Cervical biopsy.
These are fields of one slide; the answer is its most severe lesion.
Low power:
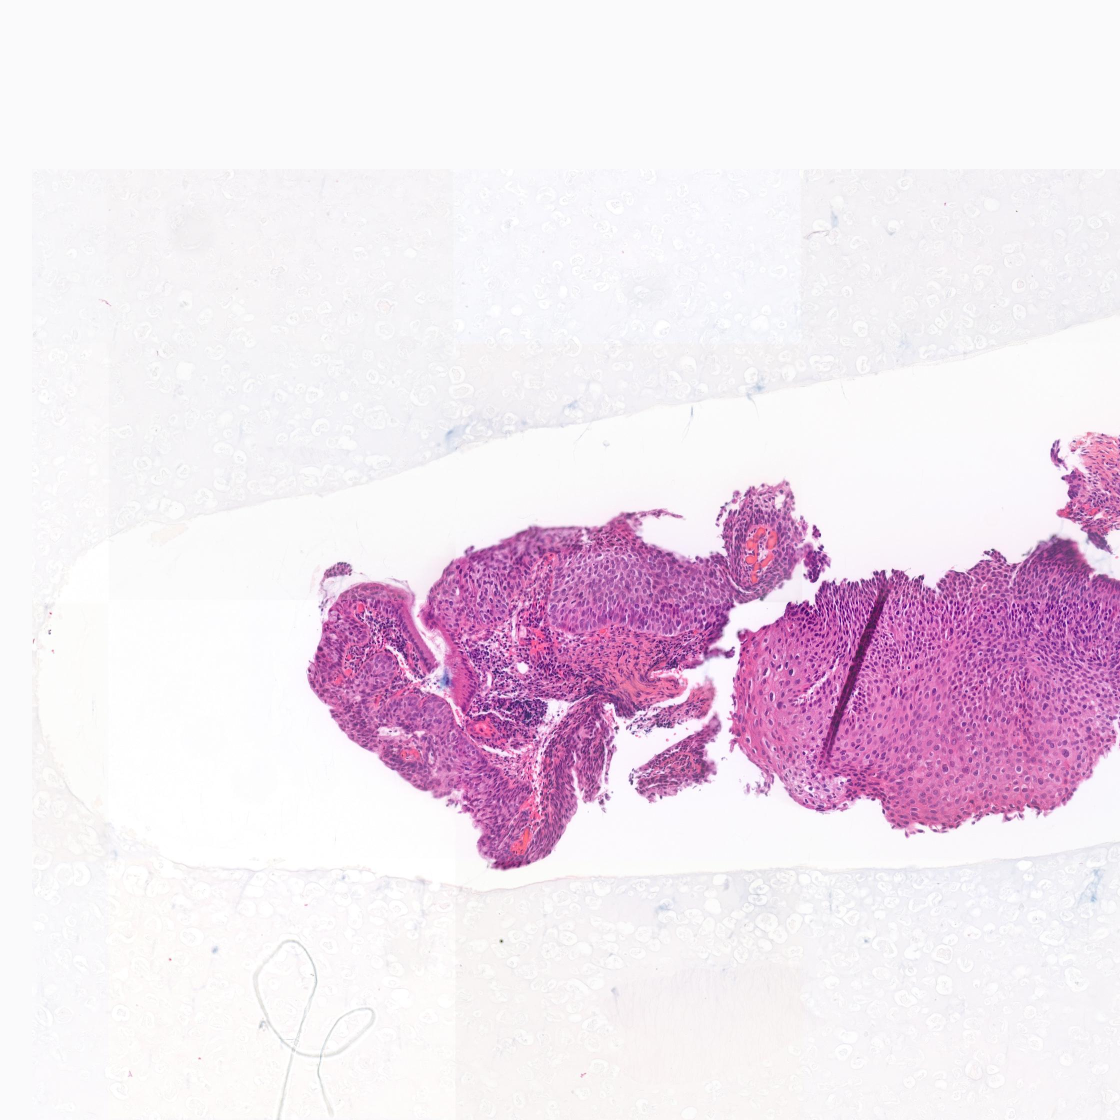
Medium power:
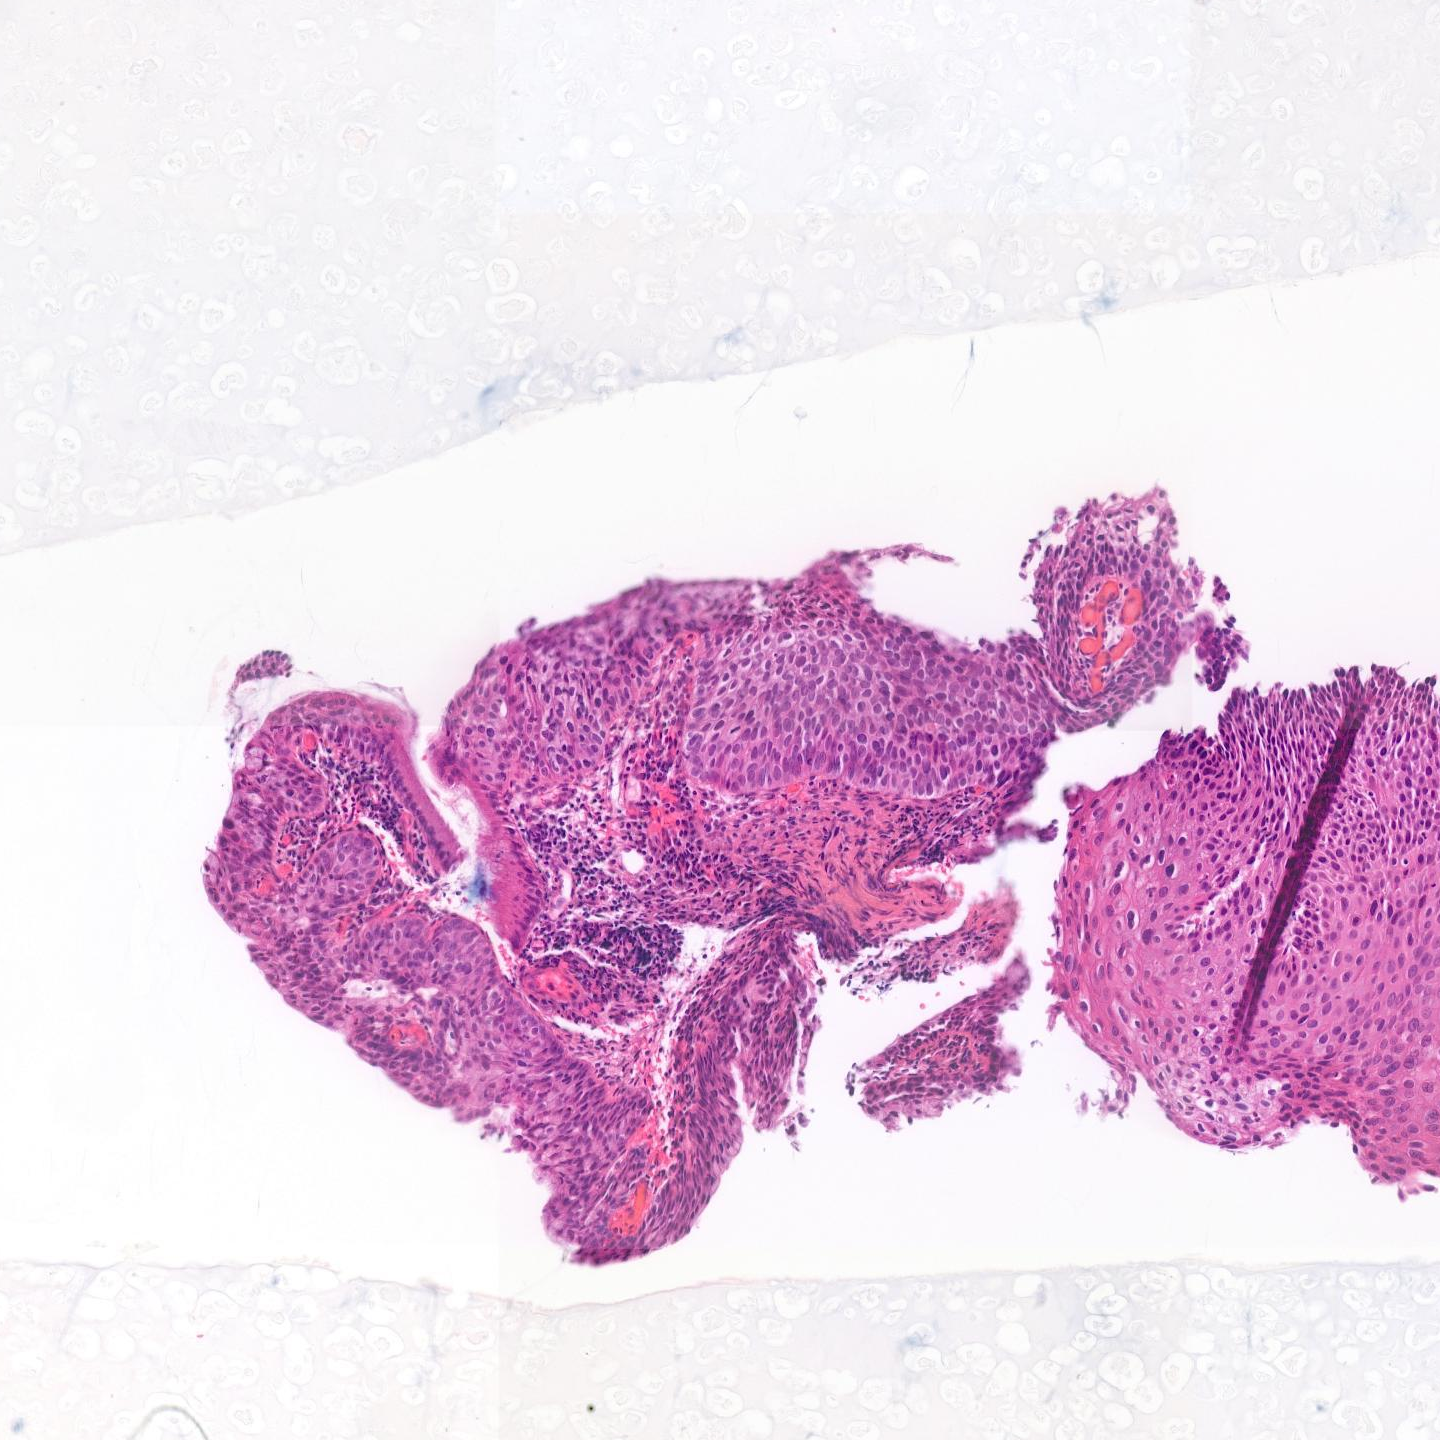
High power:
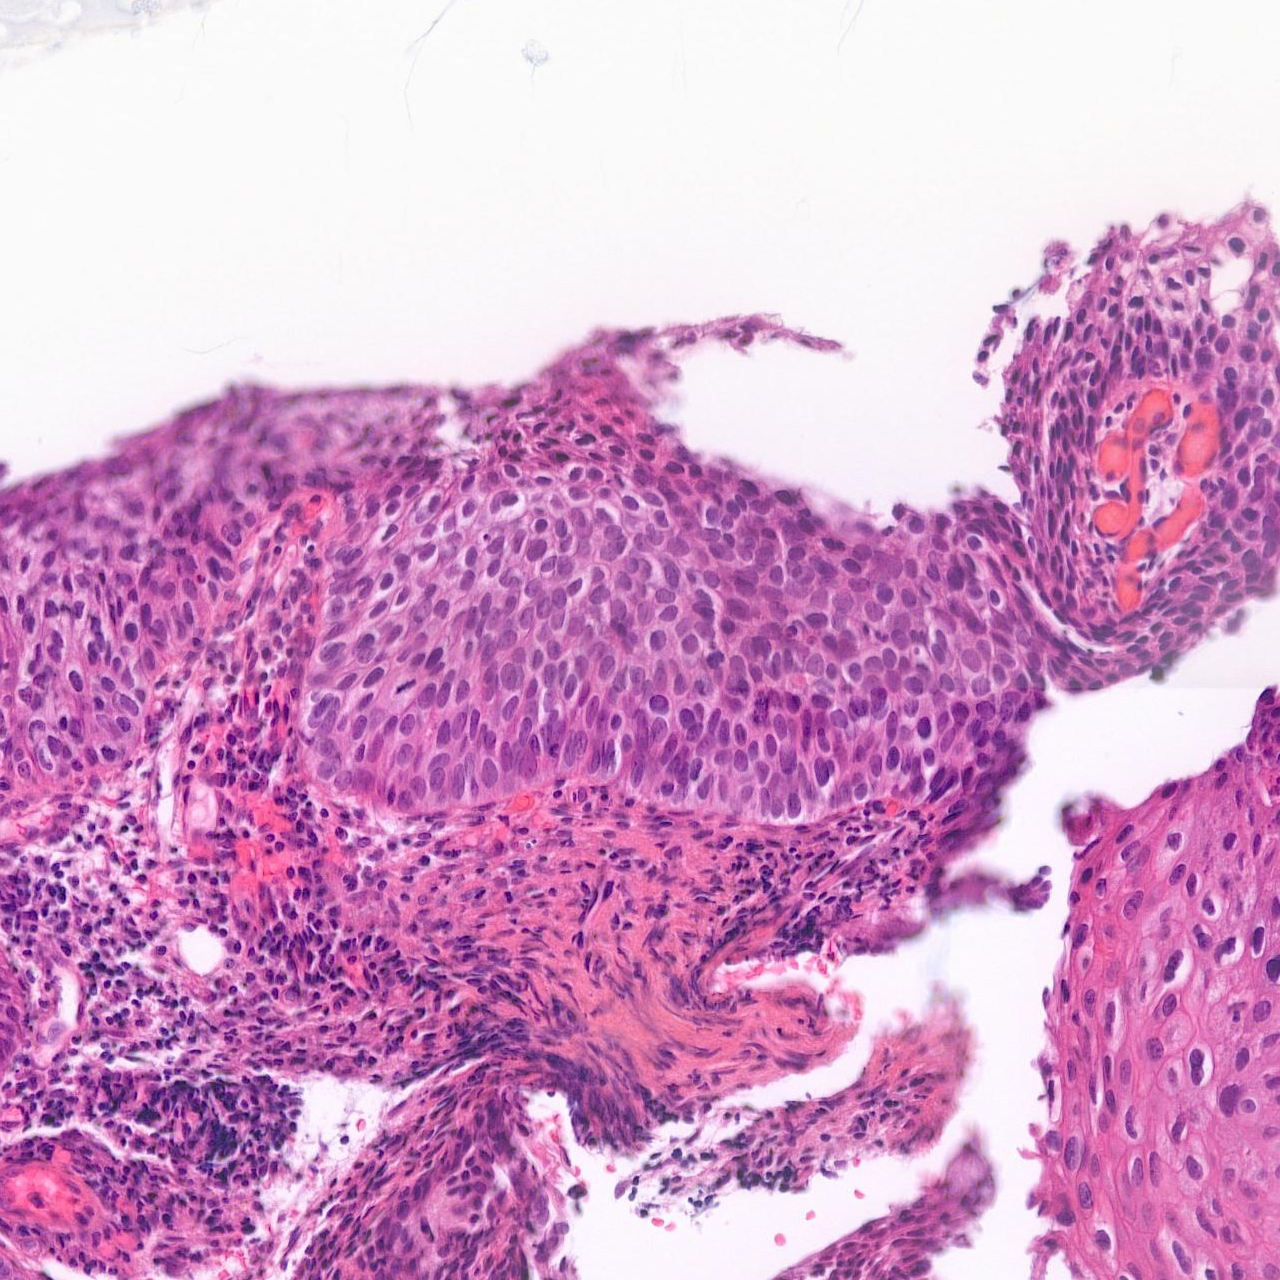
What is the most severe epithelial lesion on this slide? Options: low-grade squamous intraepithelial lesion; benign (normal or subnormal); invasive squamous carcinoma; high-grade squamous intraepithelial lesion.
High-grade squamous intraepithelial lesion.